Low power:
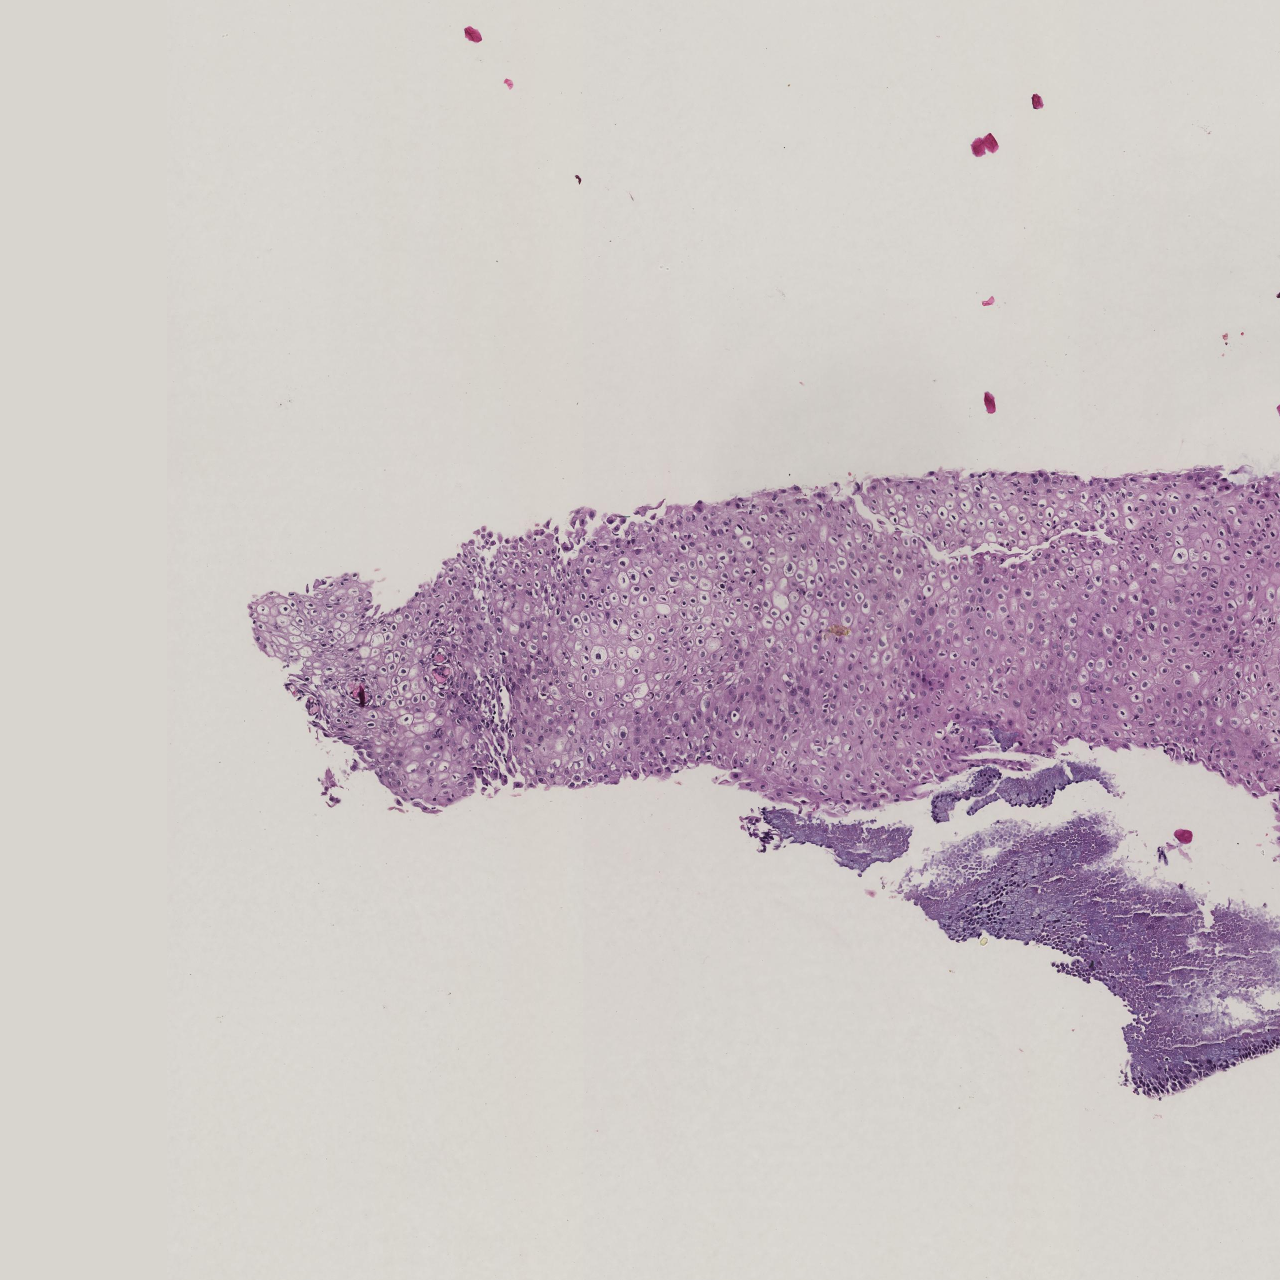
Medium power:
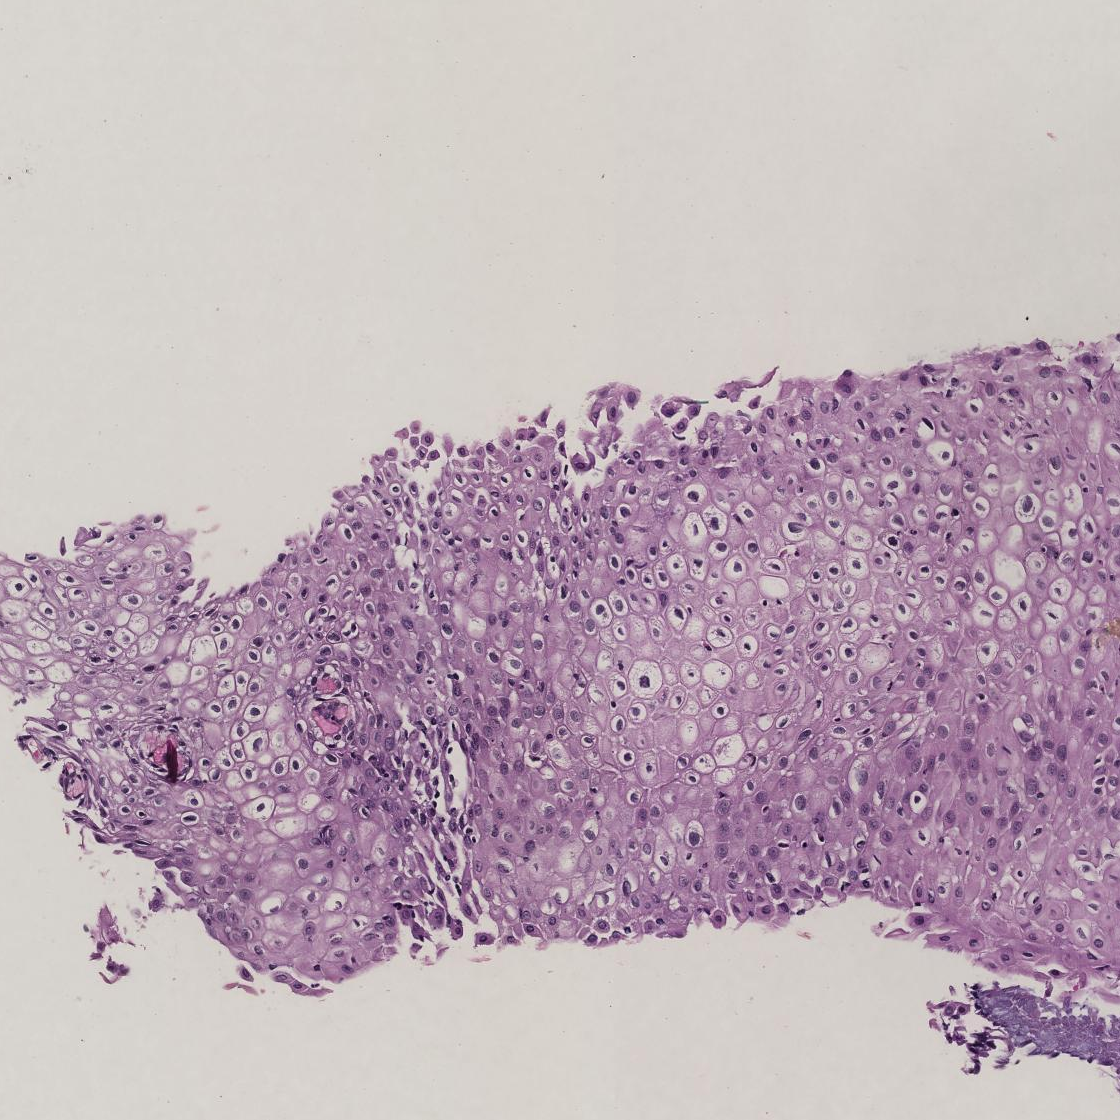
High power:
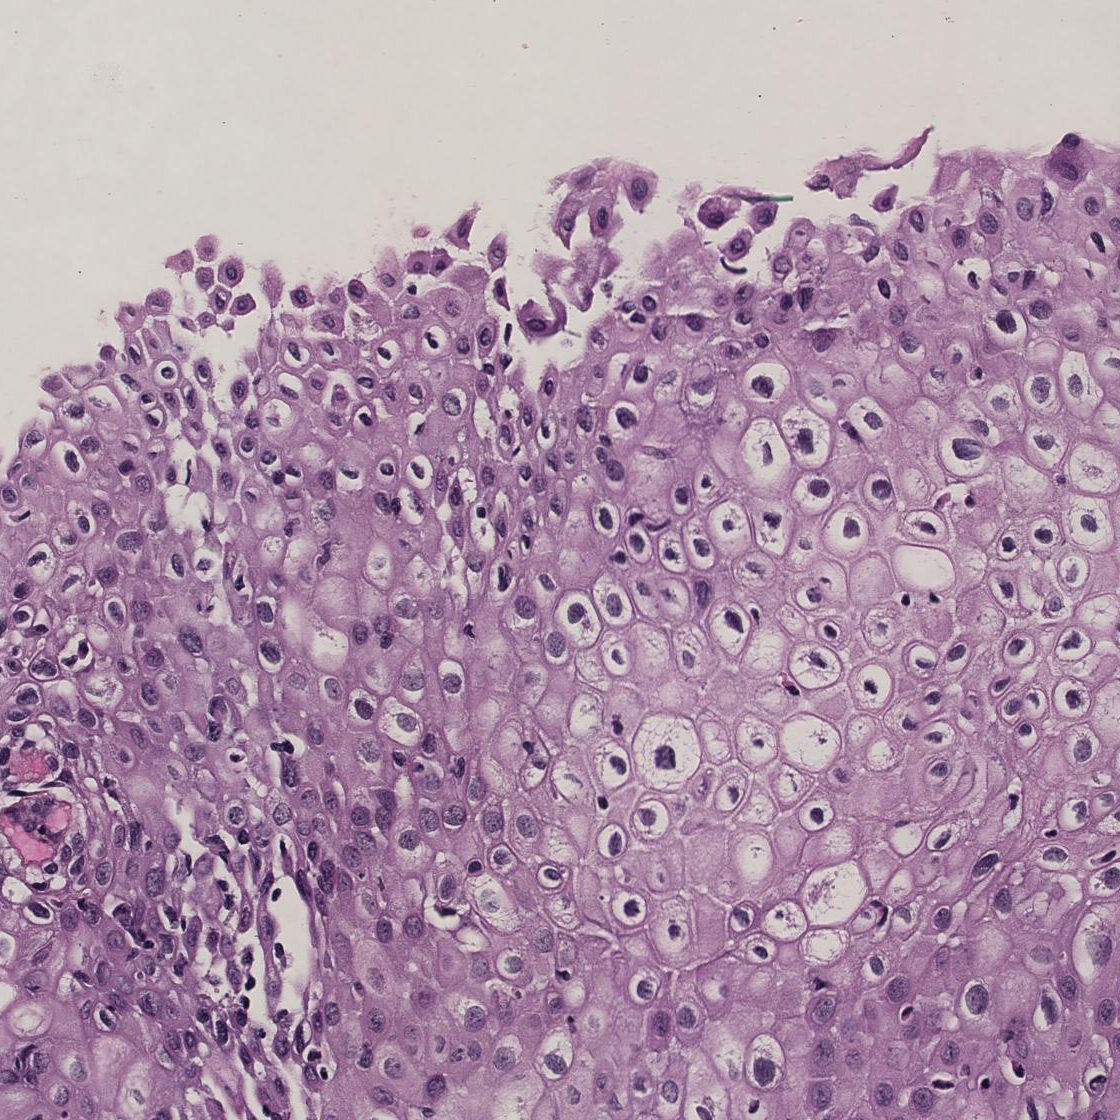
Cervical biopsy.
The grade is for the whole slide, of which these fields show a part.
Low-grade squamous intraepithelial lesion.